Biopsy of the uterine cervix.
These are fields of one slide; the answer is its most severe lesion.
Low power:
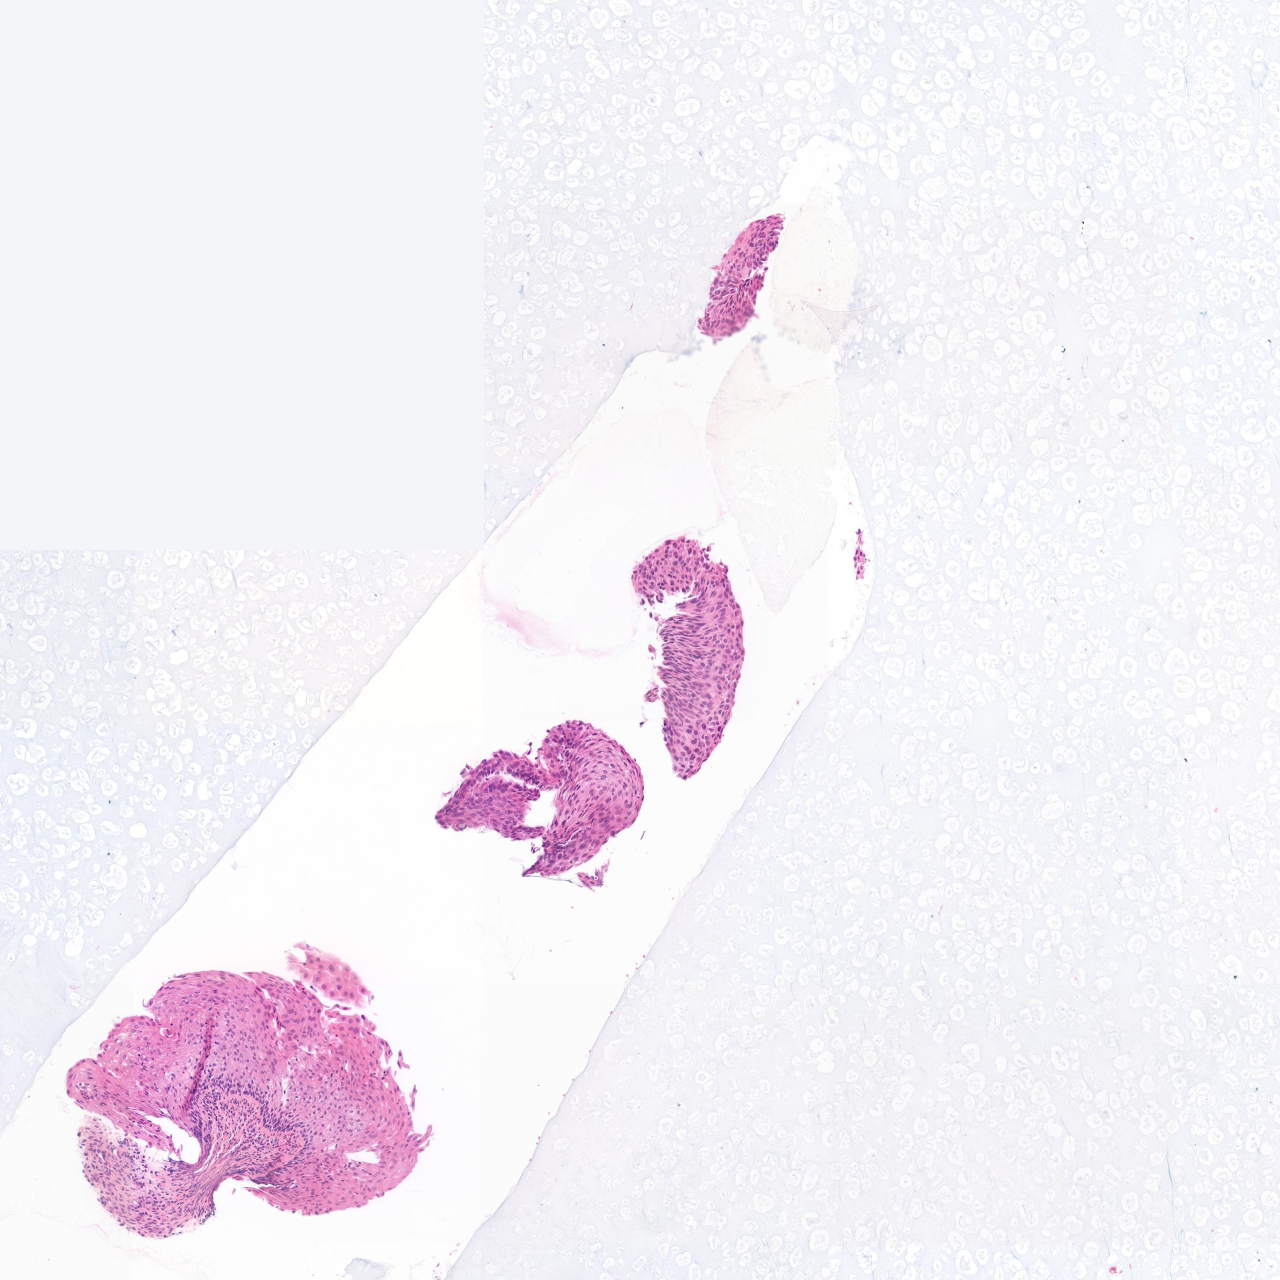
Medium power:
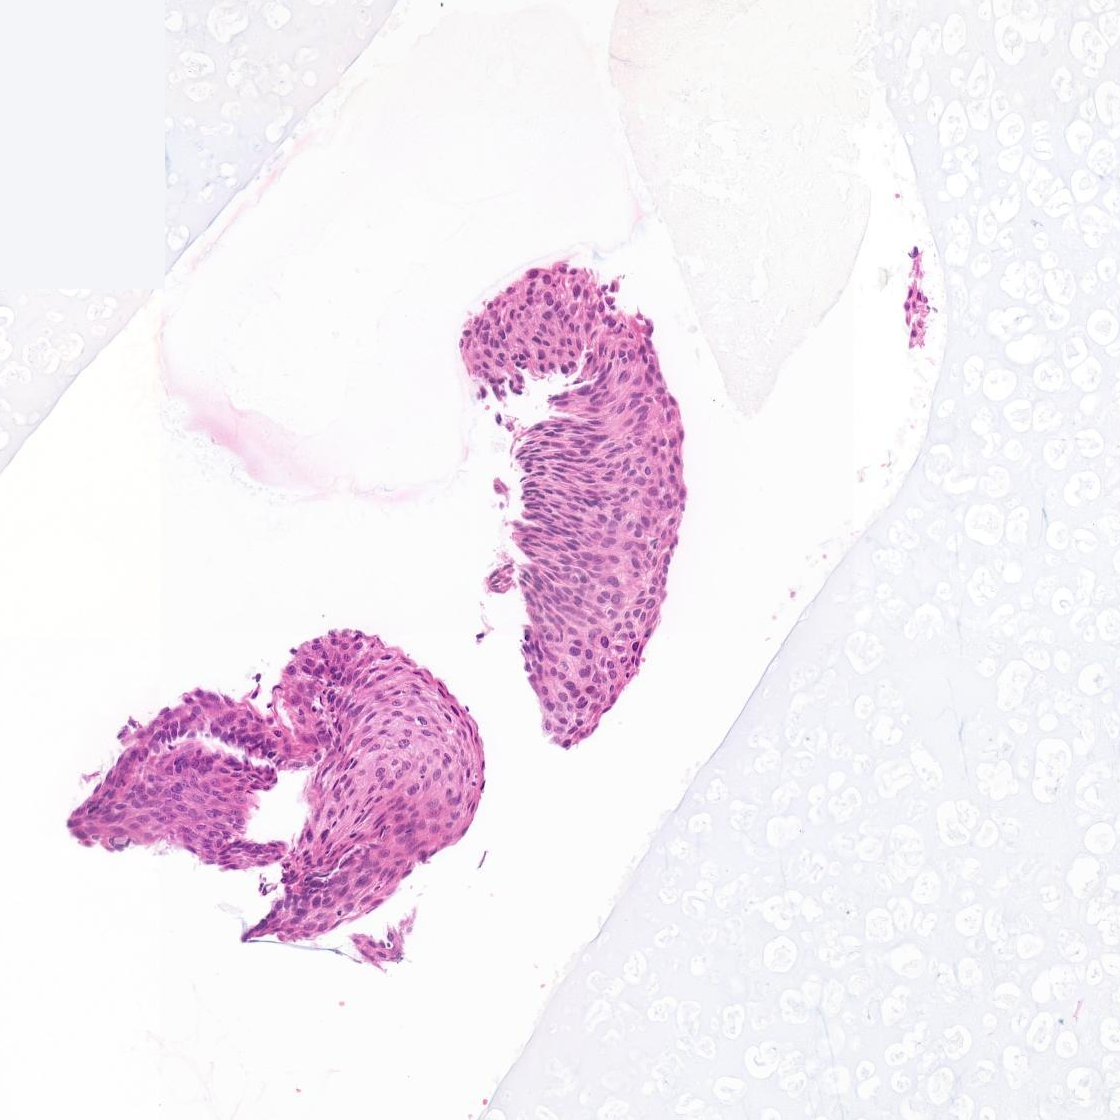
Slide grade: HSIL (high-grade squamous intraepithelial lesion).